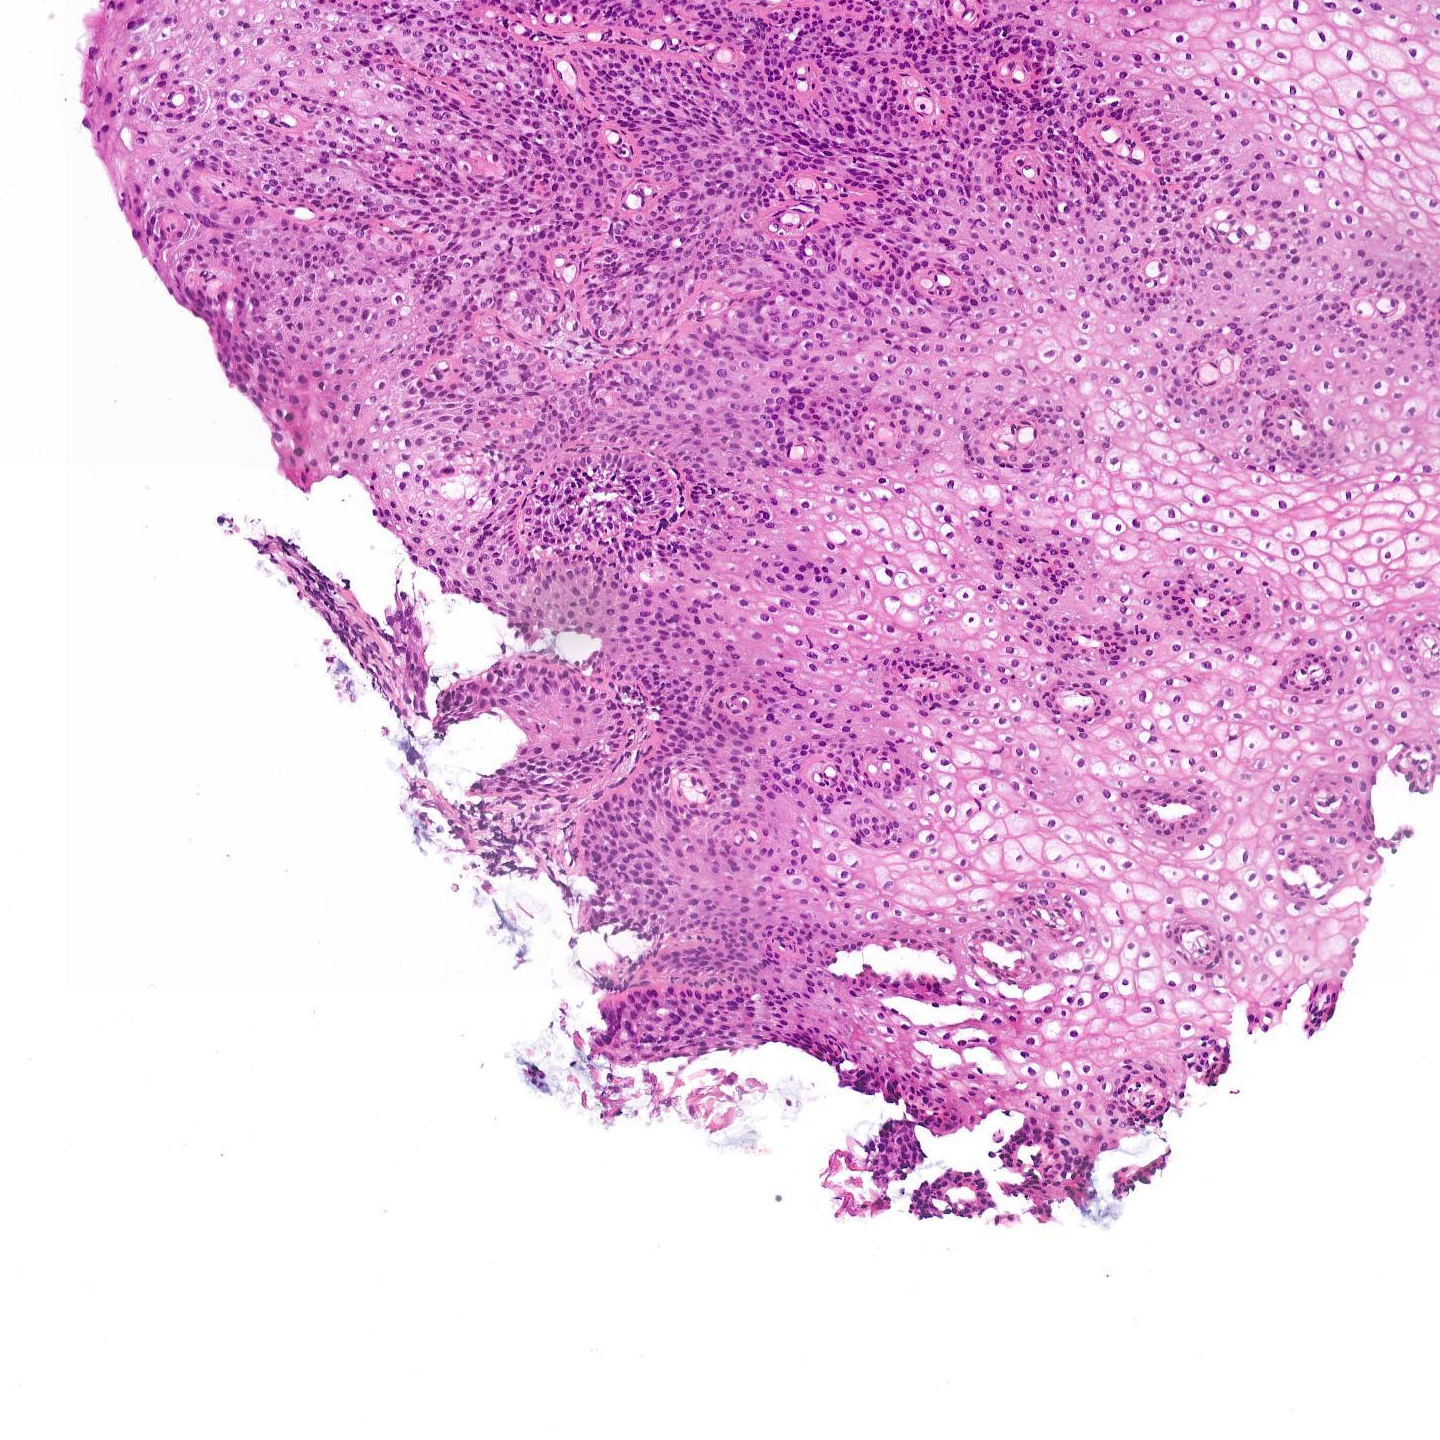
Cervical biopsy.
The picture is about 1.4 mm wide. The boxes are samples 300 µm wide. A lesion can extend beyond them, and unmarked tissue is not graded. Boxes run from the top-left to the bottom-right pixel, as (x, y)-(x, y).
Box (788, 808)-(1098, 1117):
Benign (normal or subnormal).
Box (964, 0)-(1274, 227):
Benign (normal or subnormal).